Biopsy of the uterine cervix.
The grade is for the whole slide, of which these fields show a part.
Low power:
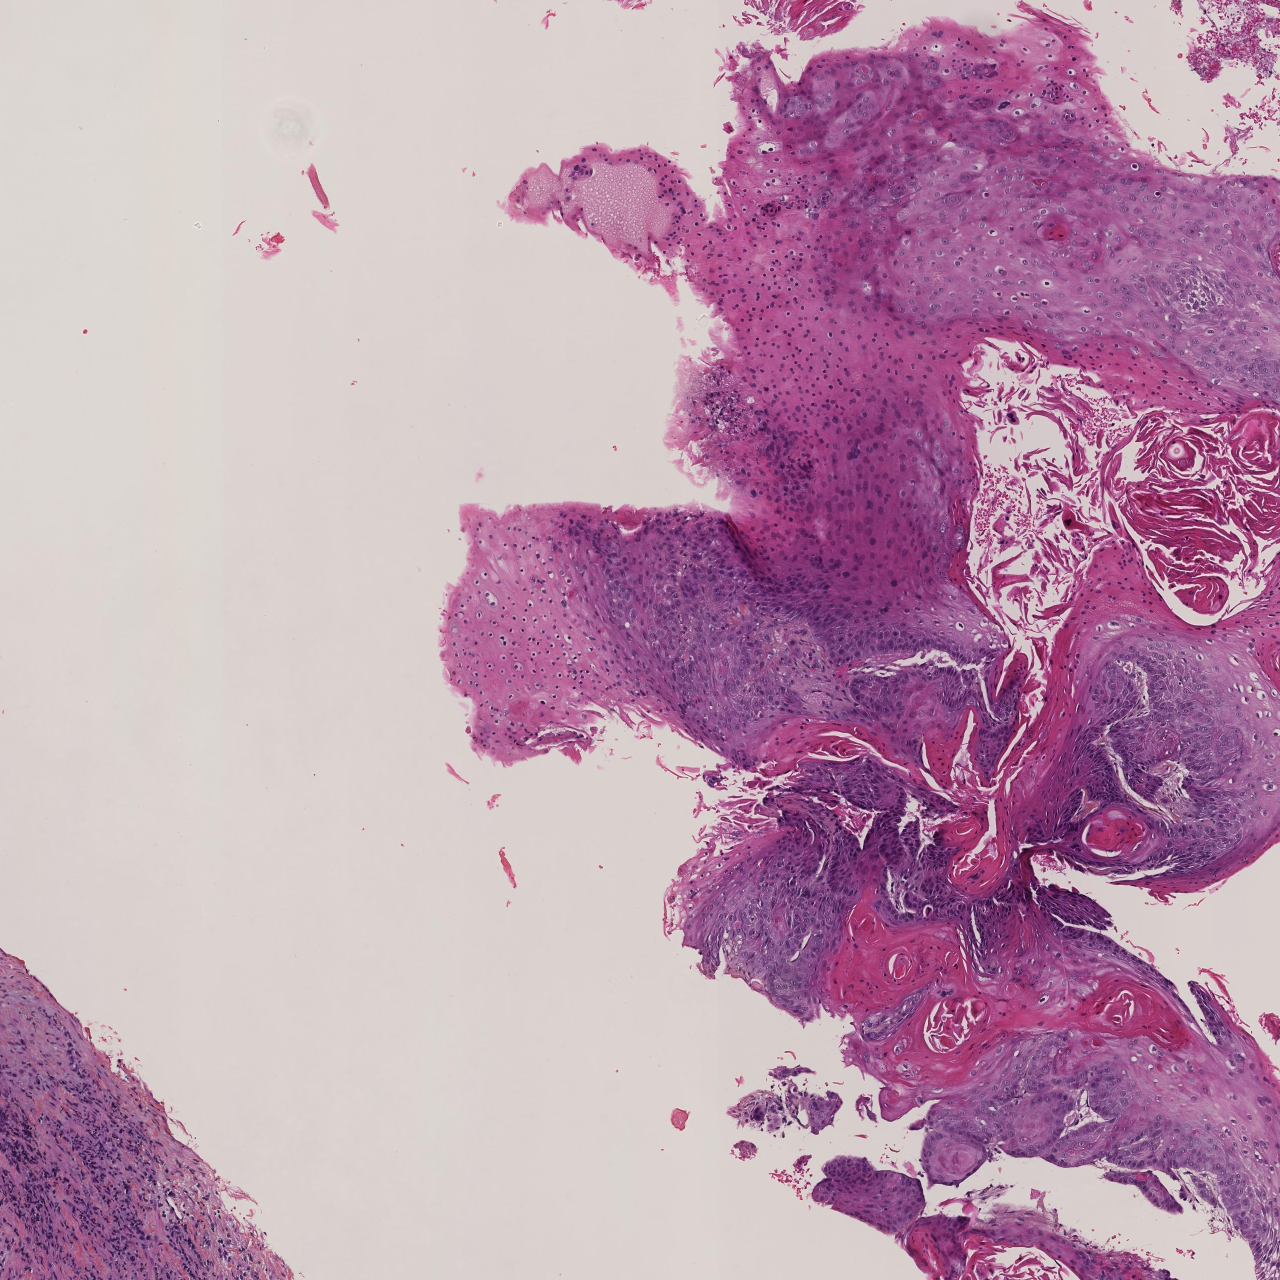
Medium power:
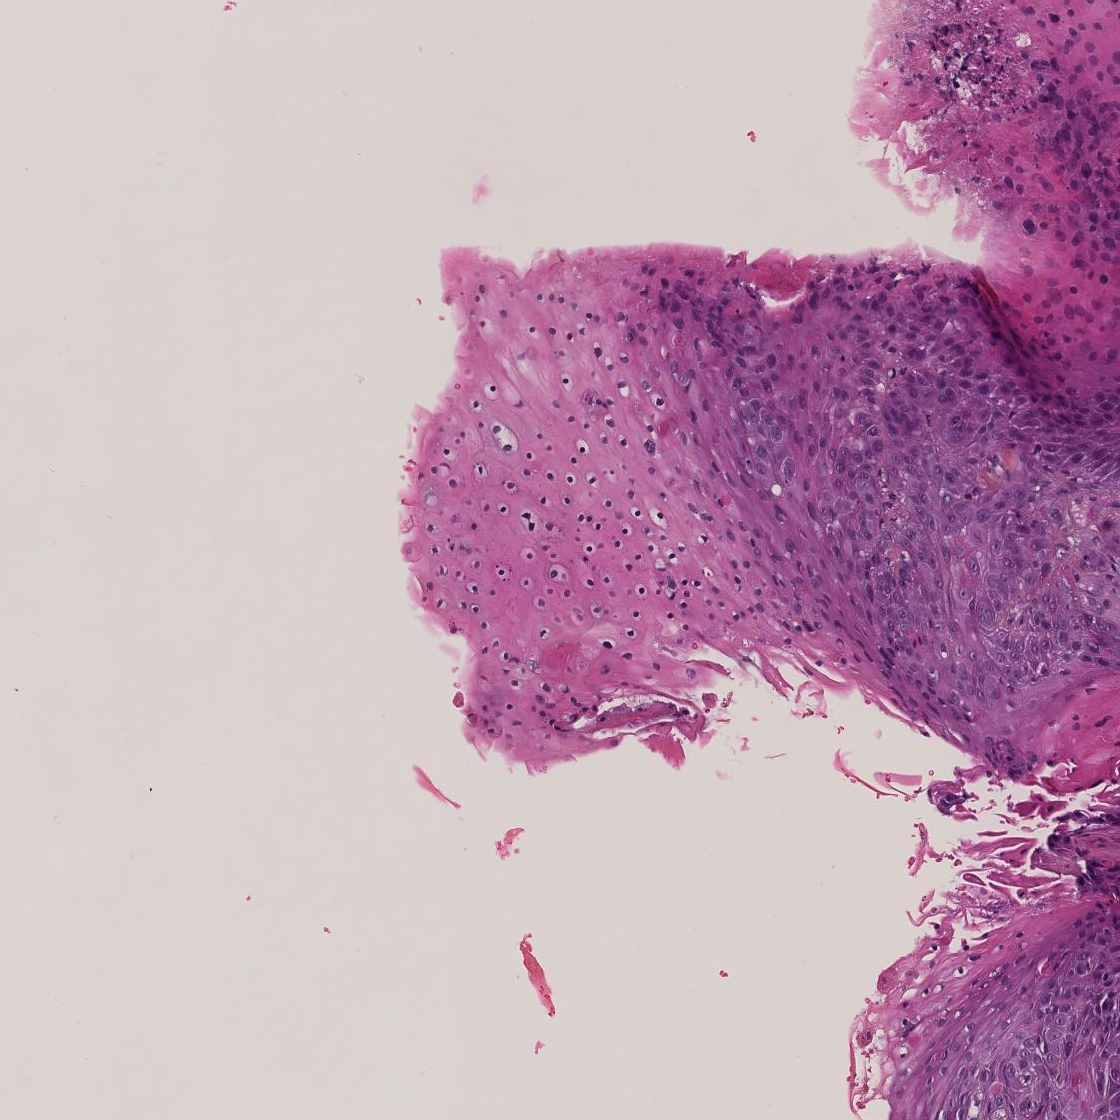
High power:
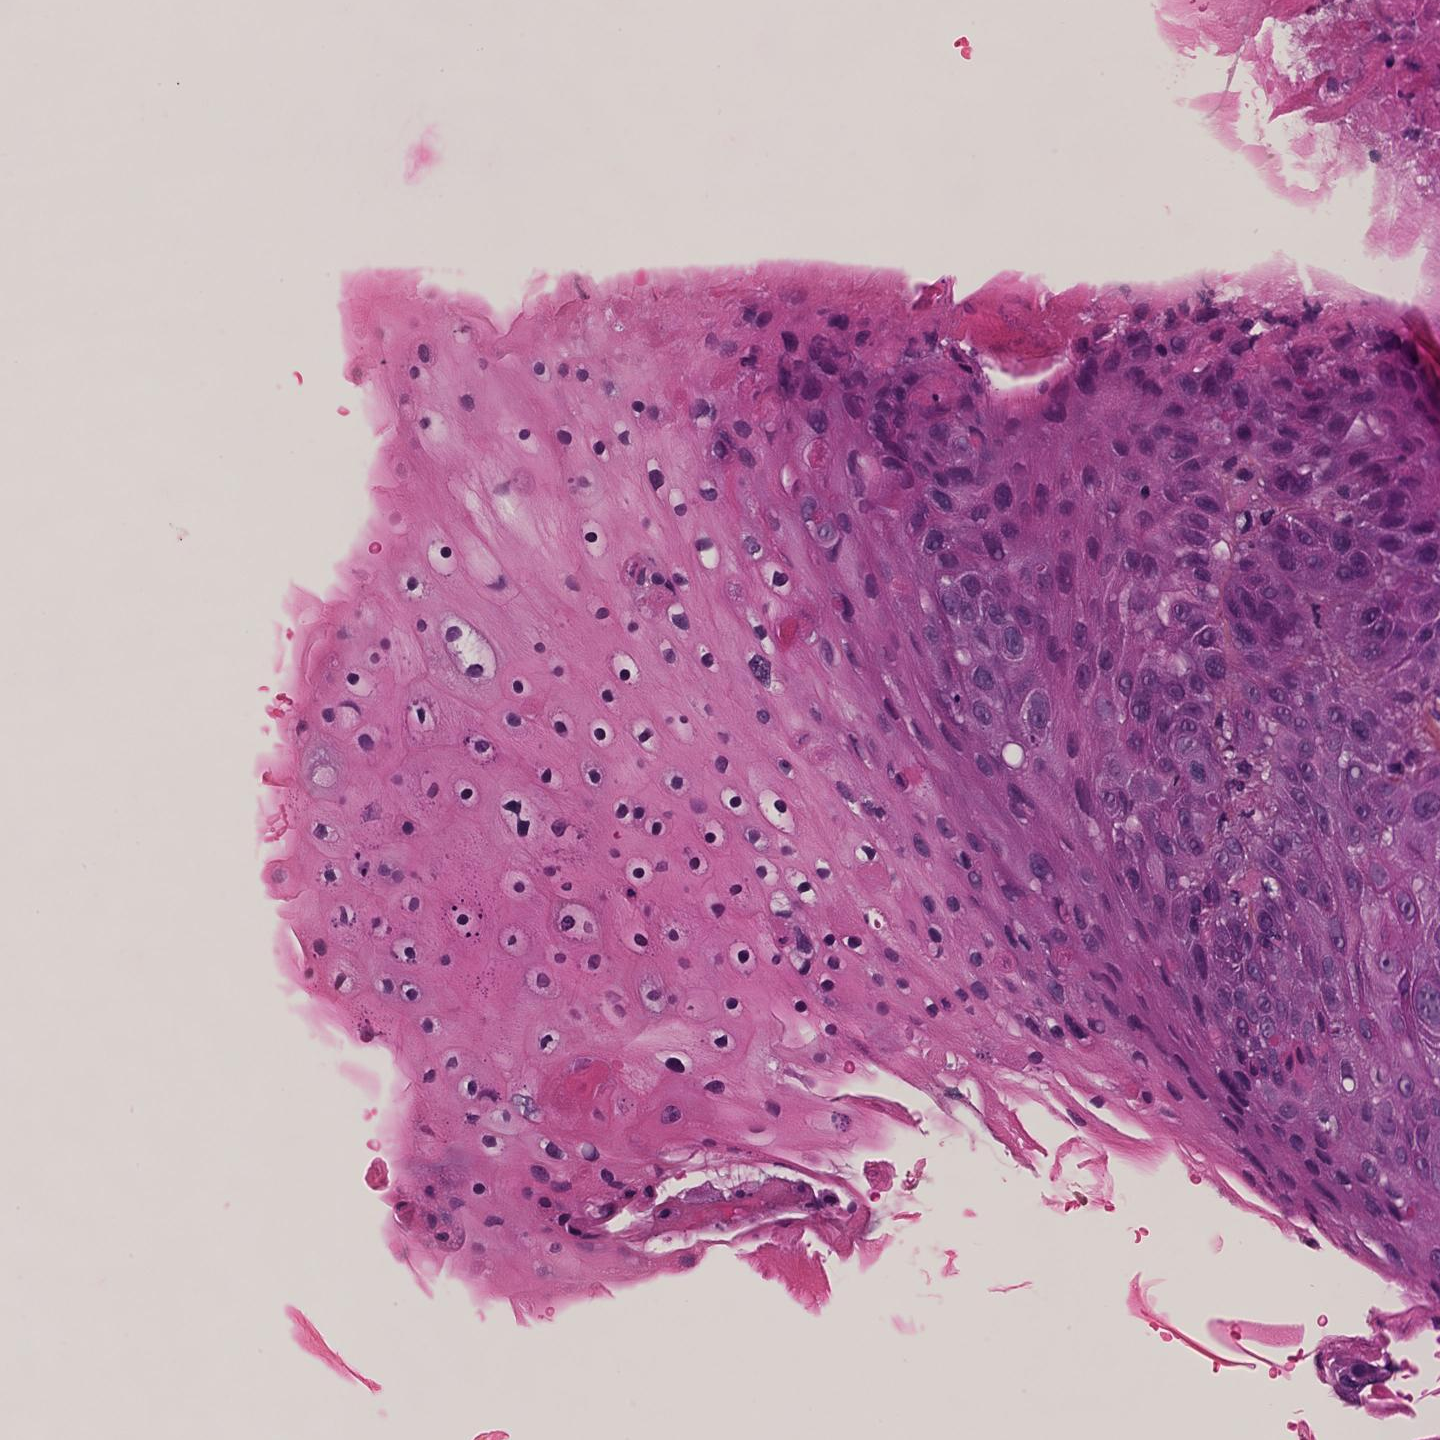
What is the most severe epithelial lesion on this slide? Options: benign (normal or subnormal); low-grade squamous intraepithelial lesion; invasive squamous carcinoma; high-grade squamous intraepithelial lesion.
Low-grade squamous intraepithelial lesion.